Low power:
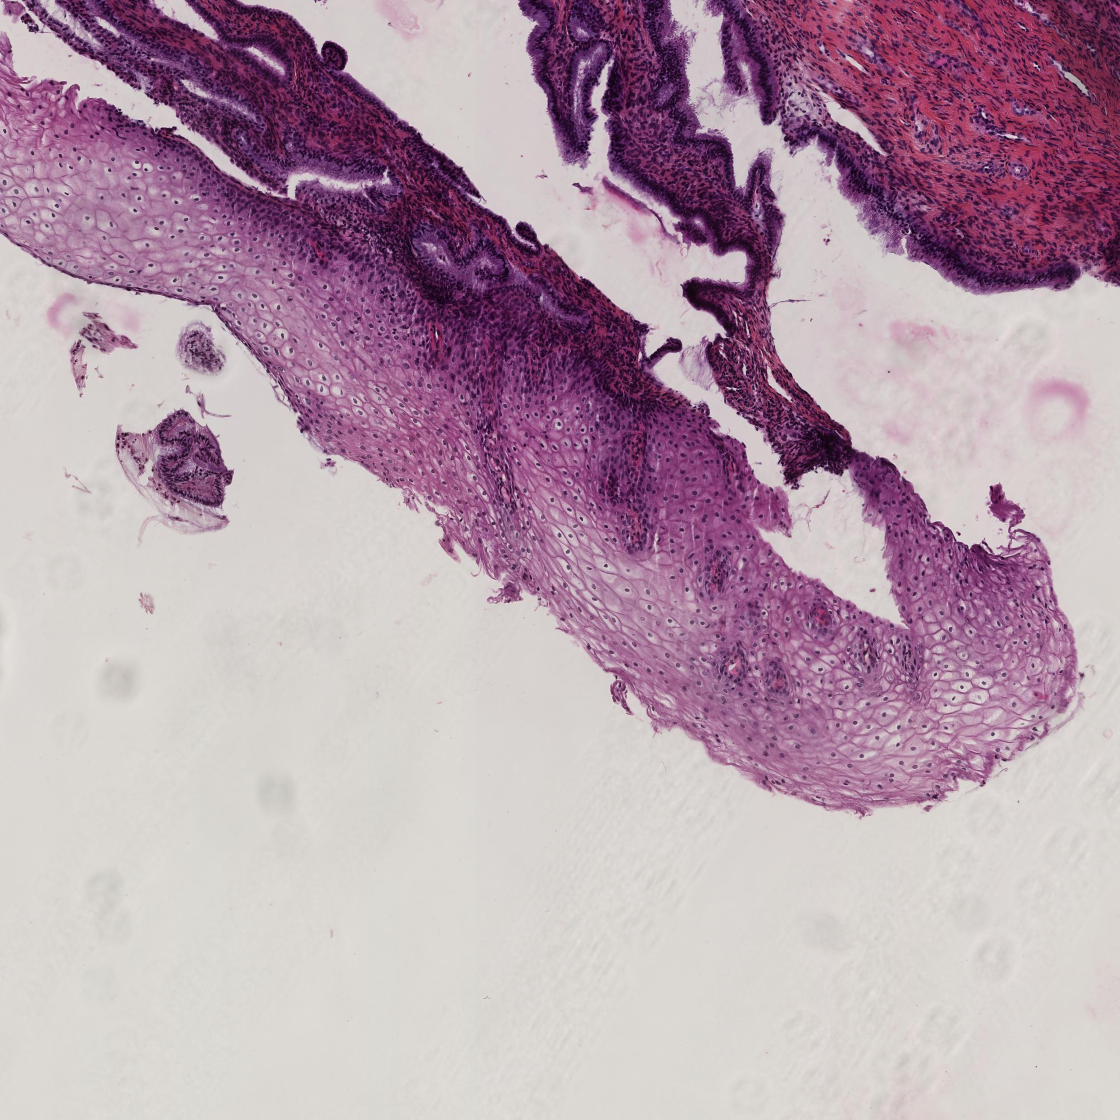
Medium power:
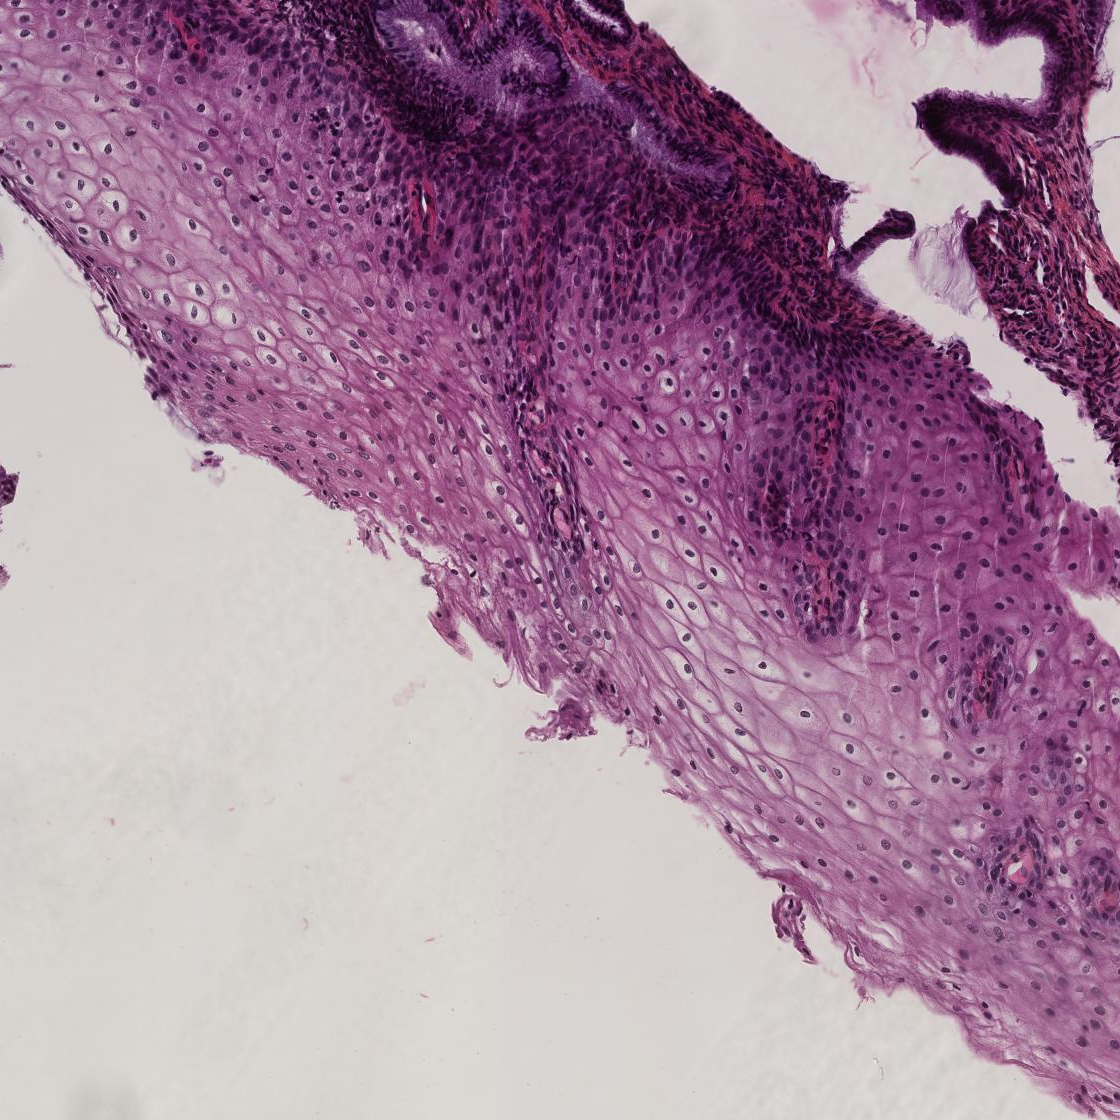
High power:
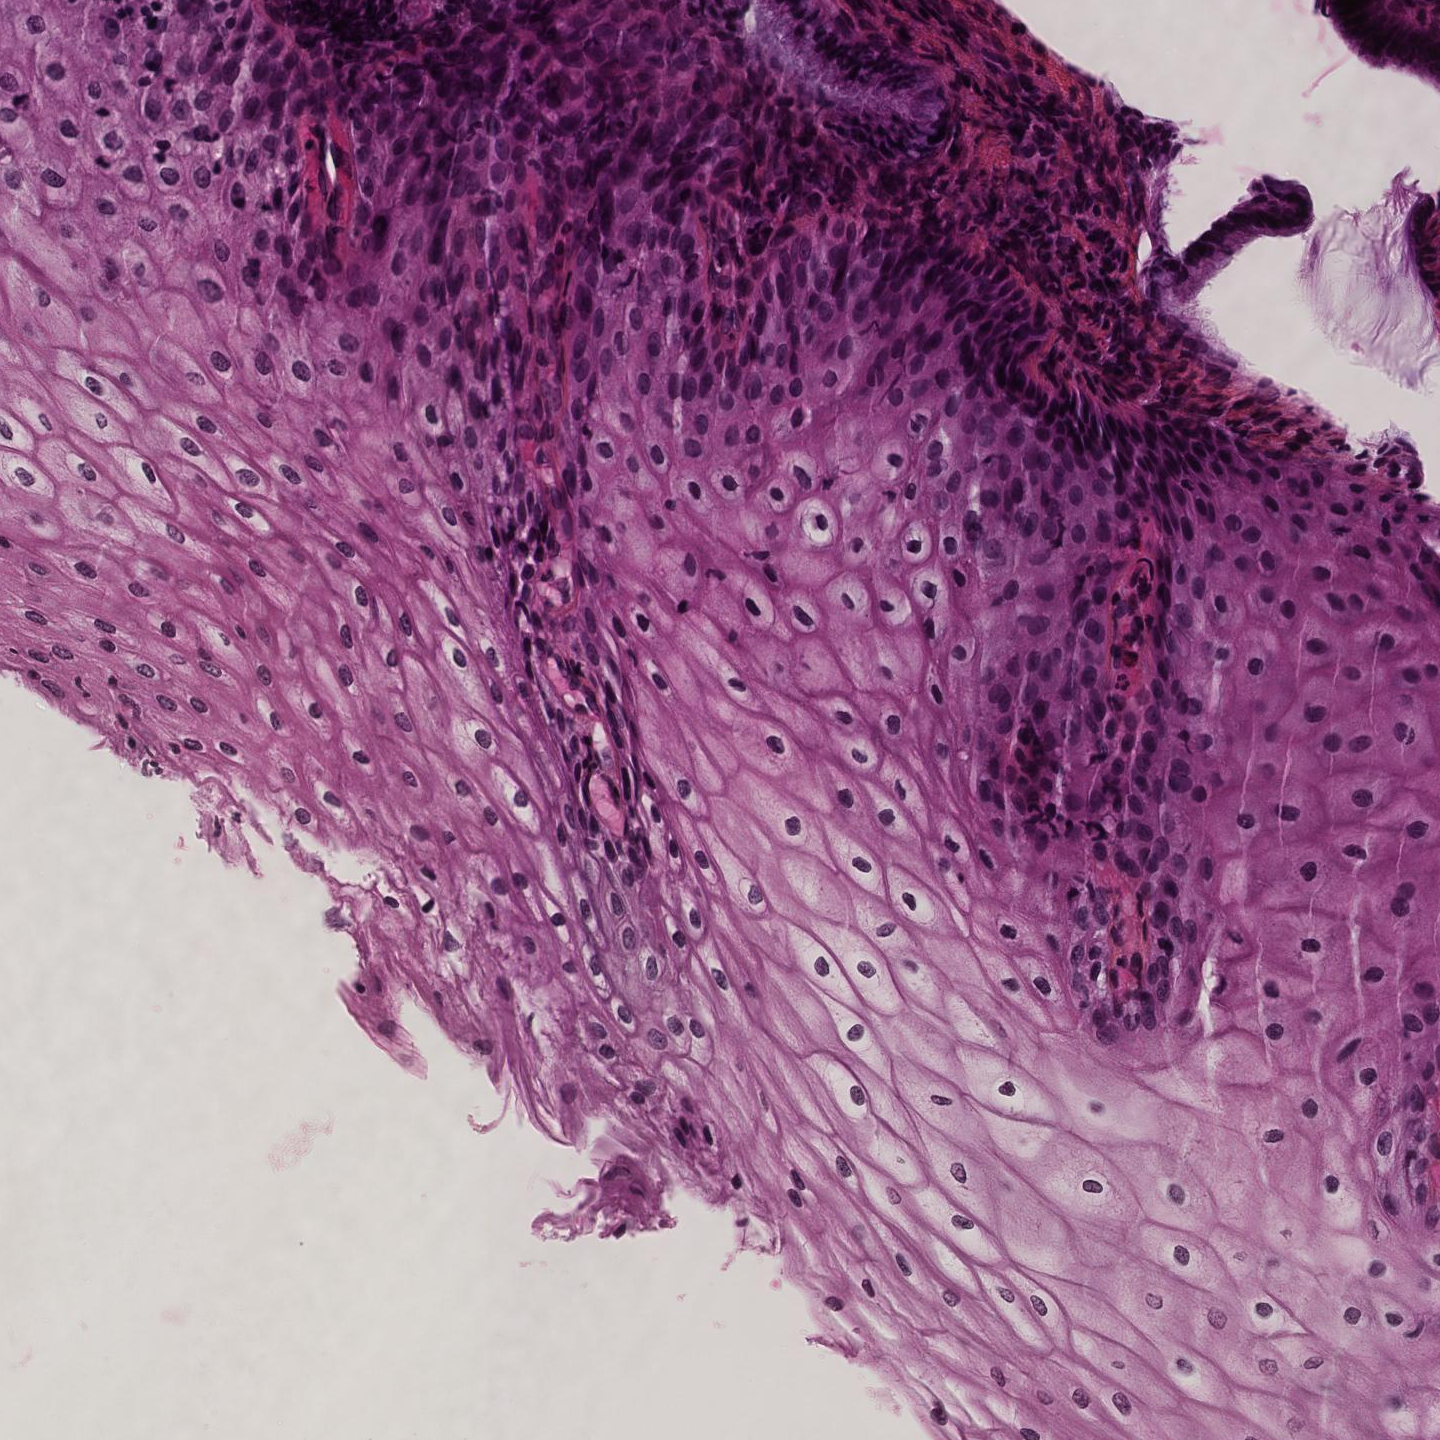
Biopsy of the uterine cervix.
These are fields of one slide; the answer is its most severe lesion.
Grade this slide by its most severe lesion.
Slide grade: benign (normal or subnormal).